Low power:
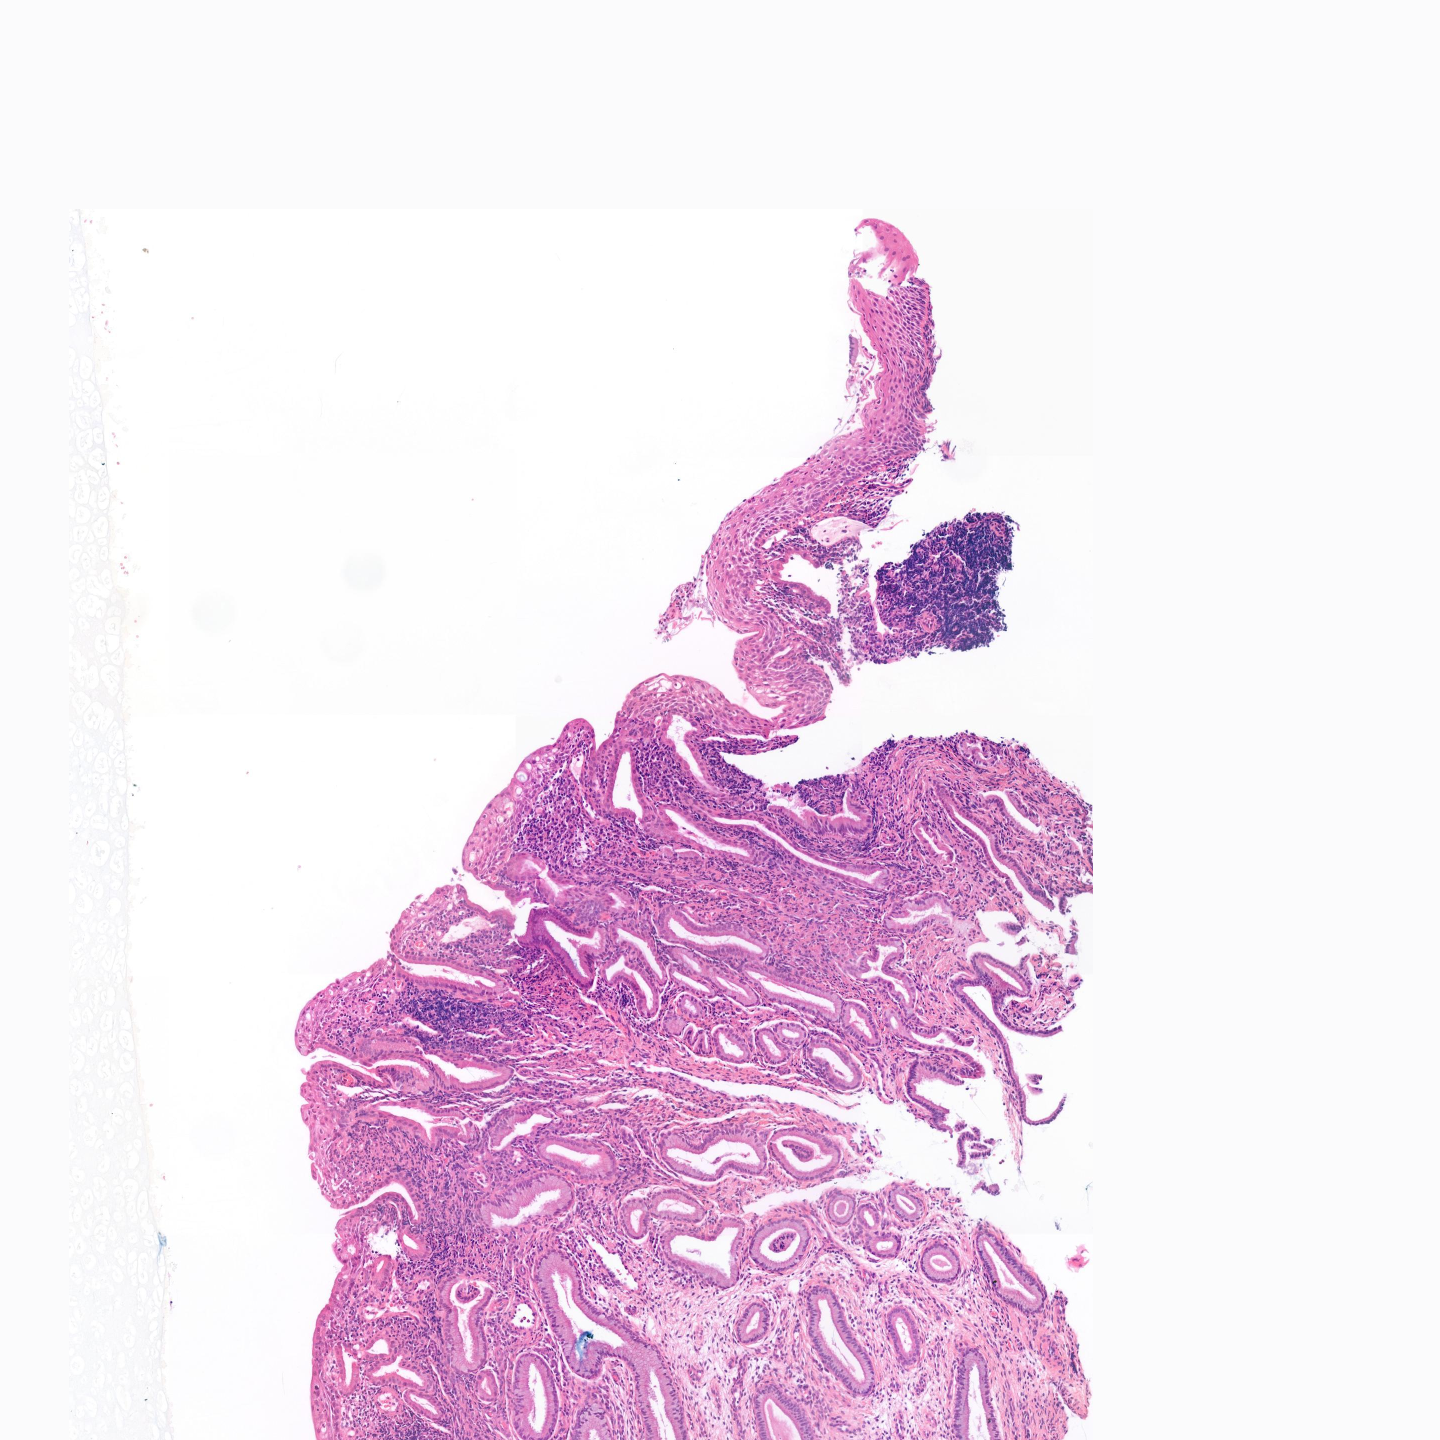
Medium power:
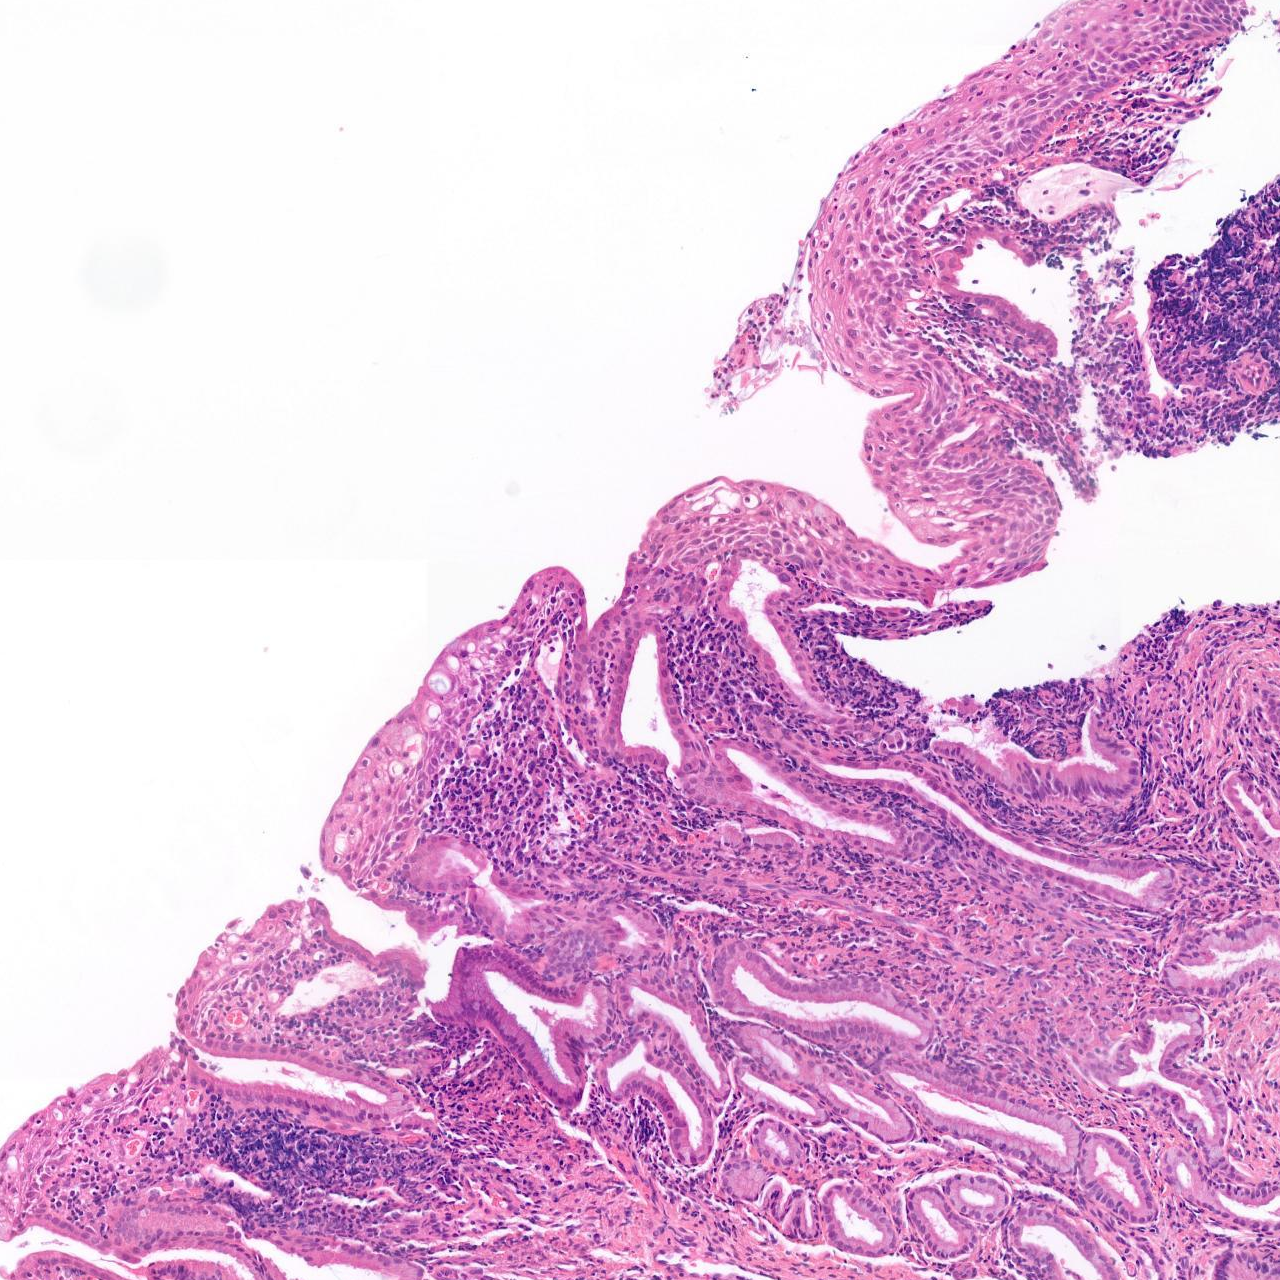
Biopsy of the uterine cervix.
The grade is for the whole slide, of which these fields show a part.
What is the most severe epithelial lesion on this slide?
Most severe finding on the slide: benign.